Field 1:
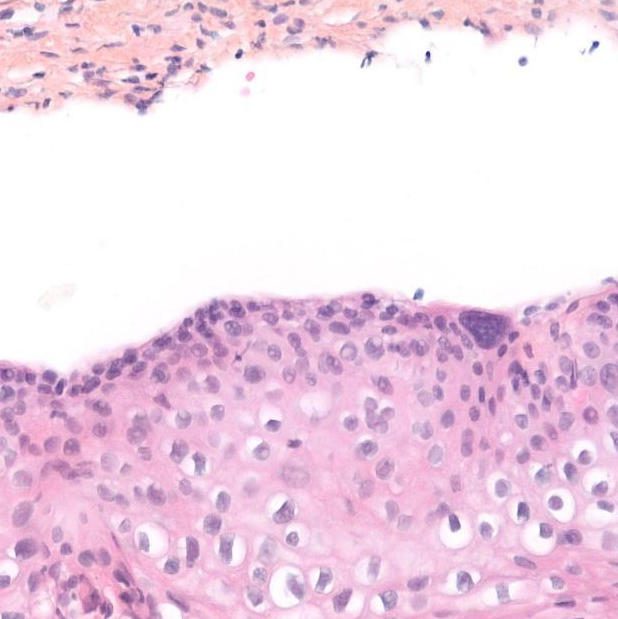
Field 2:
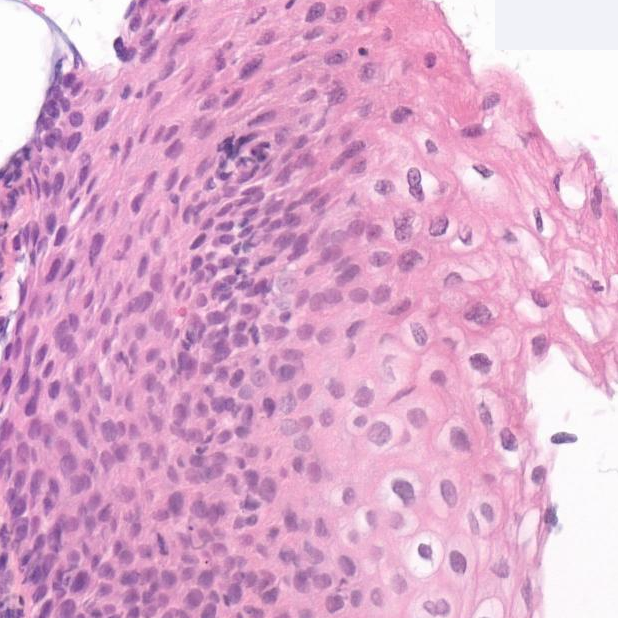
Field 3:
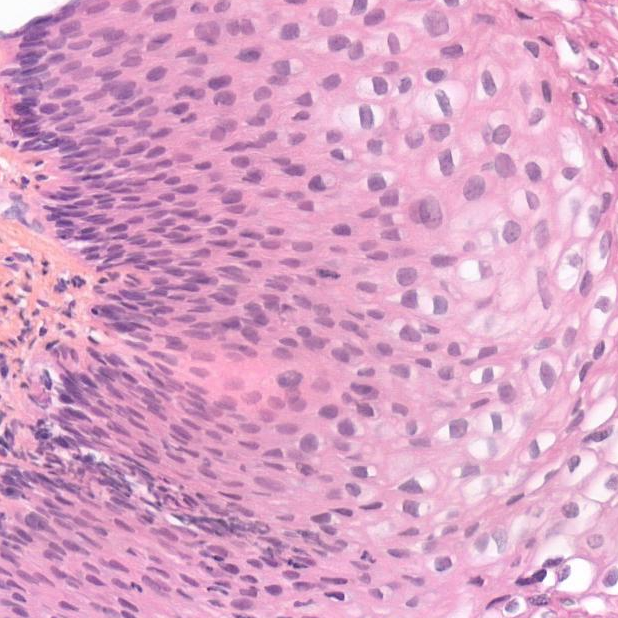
Cervical biopsy.
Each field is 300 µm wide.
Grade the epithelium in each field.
Field 1: LSIL (low-grade squamous intraepithelial lesion).
Field 2: LSIL (low-grade squamous intraepithelial lesion).
Field 3: LSIL (low-grade squamous intraepithelial lesion).